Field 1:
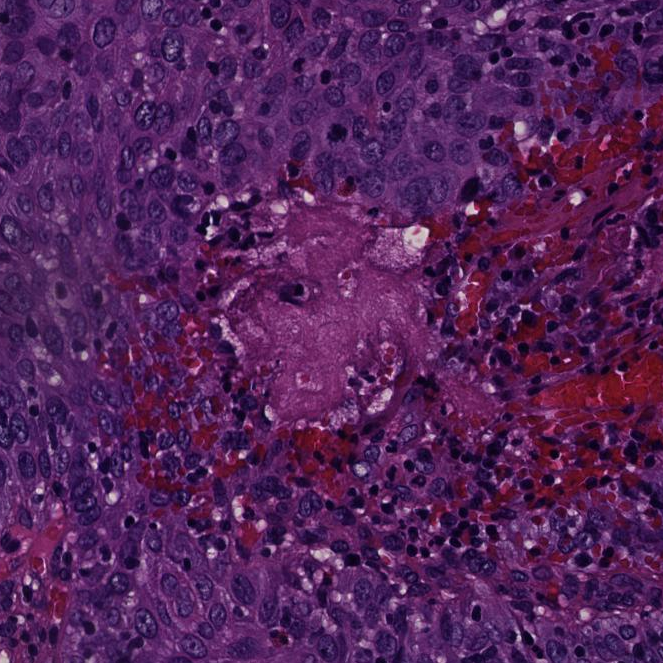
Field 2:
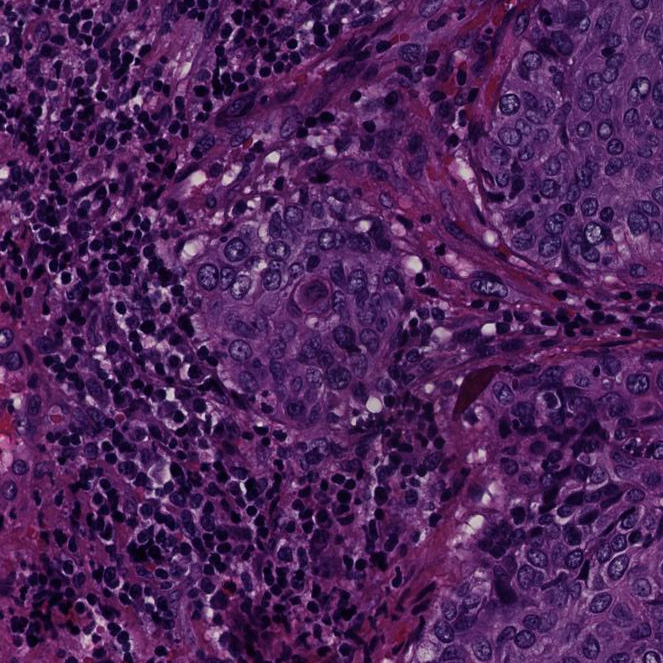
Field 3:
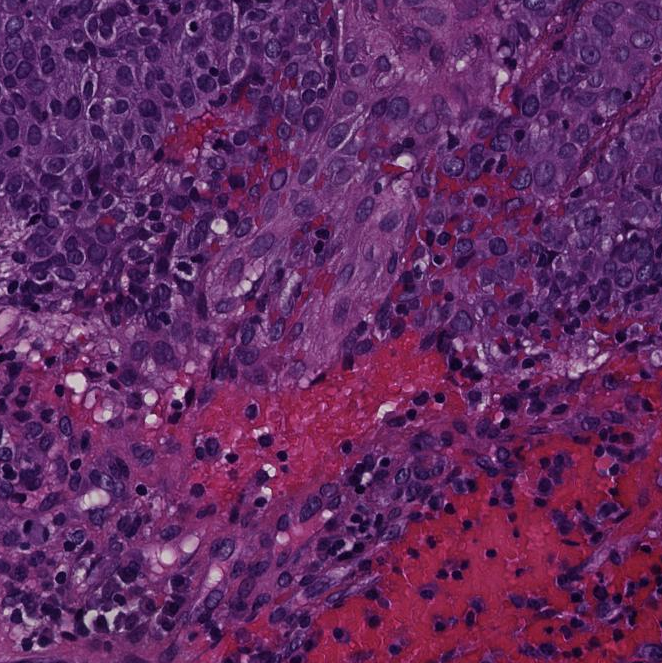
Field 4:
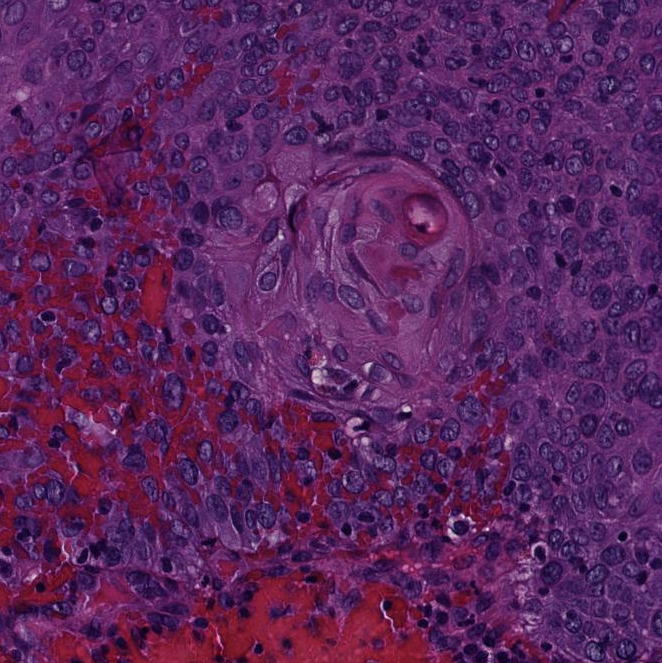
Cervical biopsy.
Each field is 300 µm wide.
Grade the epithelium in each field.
Field 1: invasive cancer (squamous carcinoma).
Field 2: invasive cancer (squamous carcinoma).
Field 3: invasive cancer (squamous carcinoma).
Field 4: invasive cancer (squamous carcinoma).